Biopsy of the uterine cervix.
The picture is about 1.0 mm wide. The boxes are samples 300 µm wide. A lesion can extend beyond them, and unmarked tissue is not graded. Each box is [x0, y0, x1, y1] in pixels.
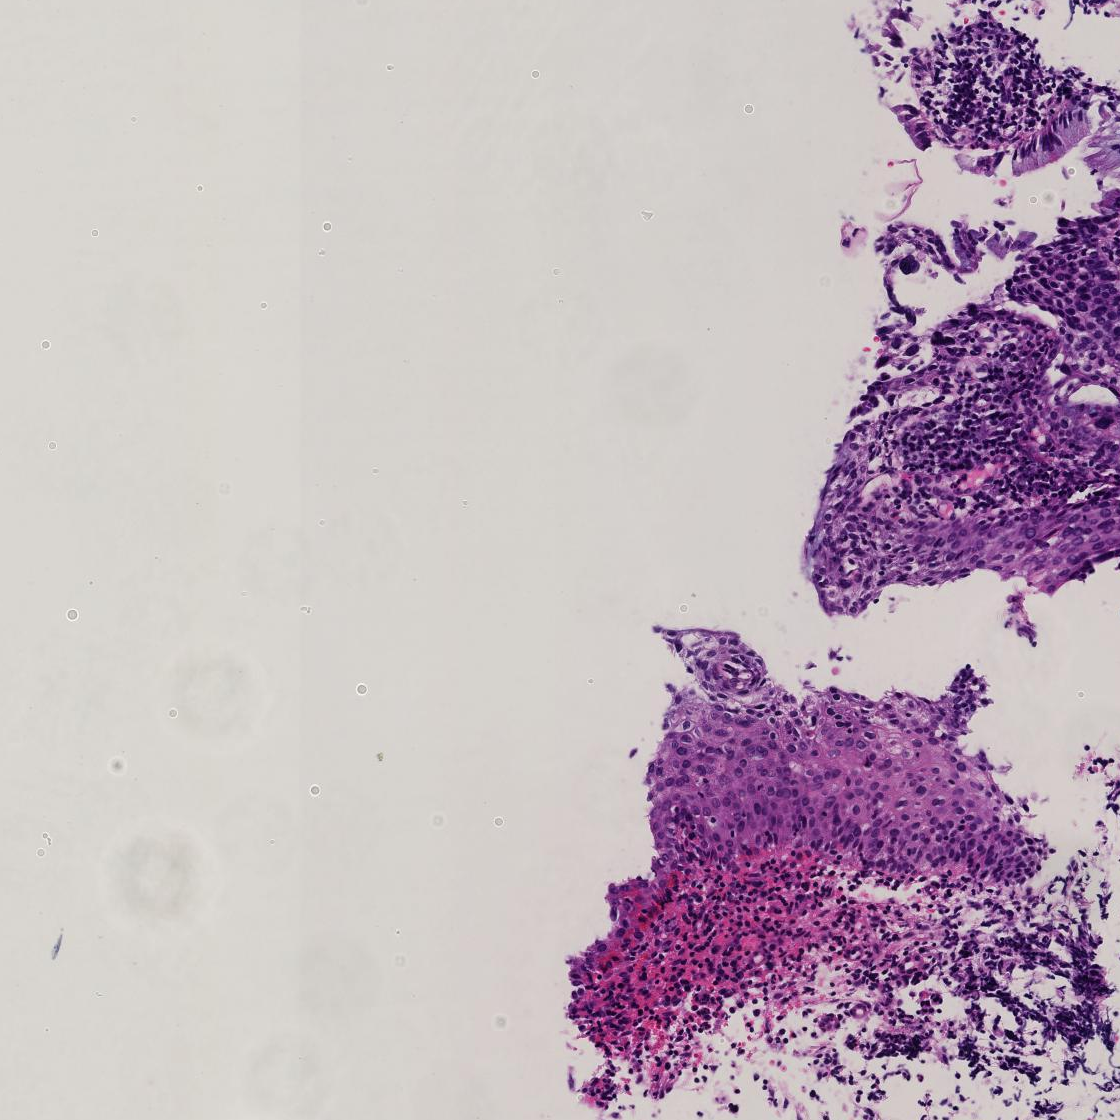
HSIL (high-grade squamous intraepithelial lesion): [586, 621, 917, 953]